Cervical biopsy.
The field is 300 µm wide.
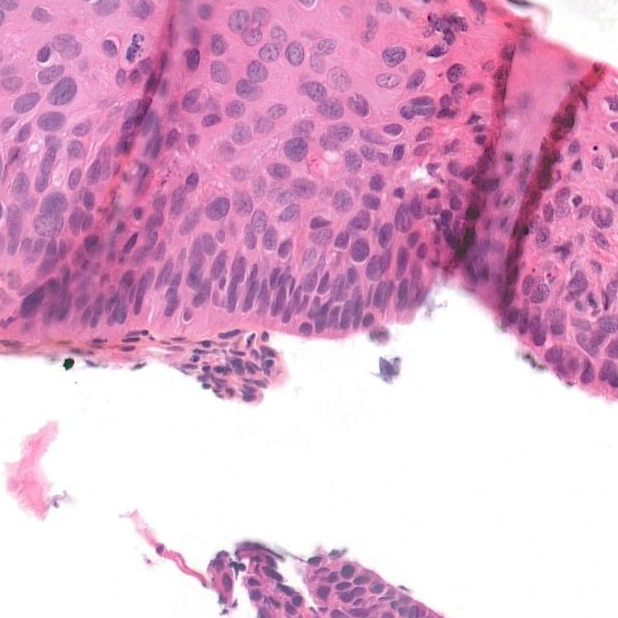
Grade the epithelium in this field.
High-grade squamous intraepithelial lesion.